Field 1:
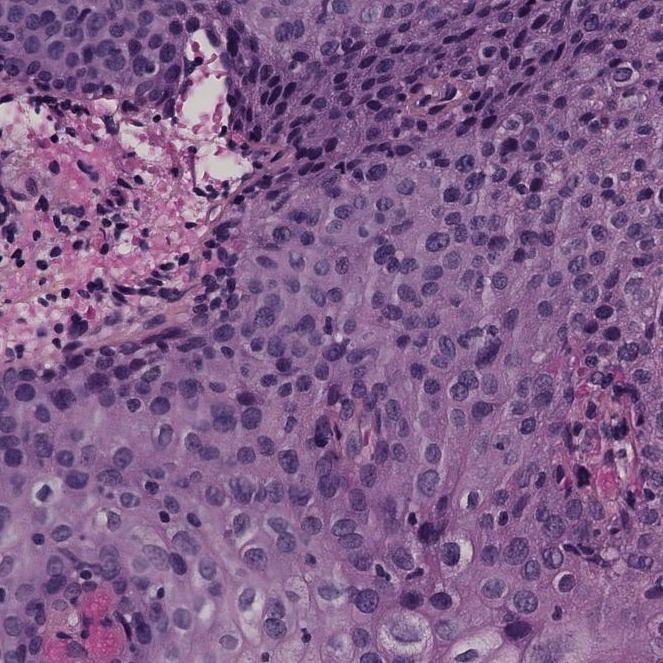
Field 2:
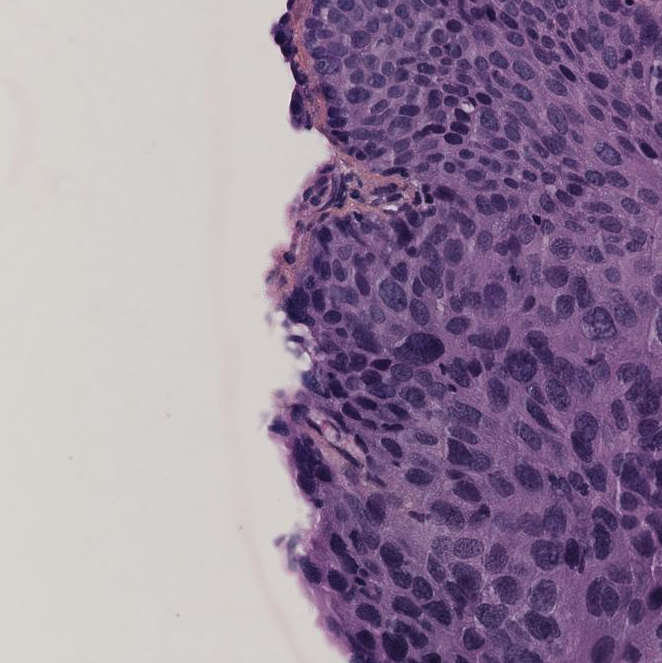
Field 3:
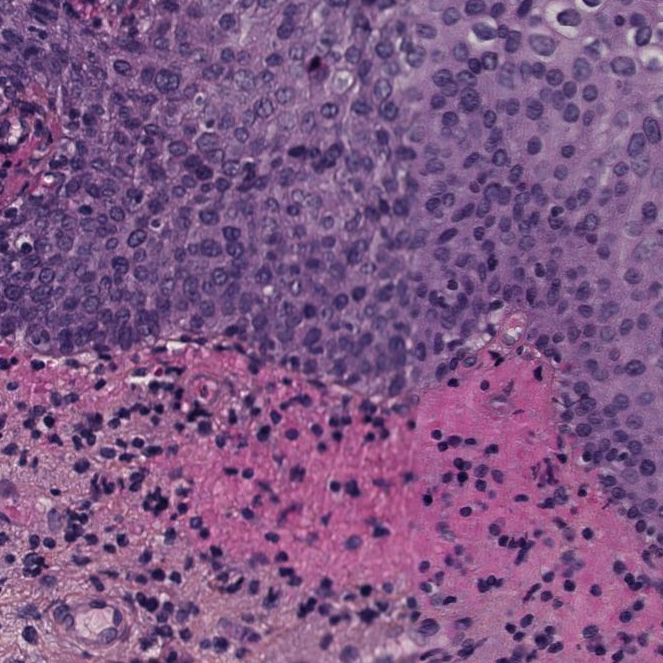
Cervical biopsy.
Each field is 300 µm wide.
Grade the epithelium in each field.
Field 1: HSIL (high-grade squamous intraepithelial lesion).
Field 2: HSIL (high-grade squamous intraepithelial lesion).
Field 3: HSIL (high-grade squamous intraepithelial lesion).